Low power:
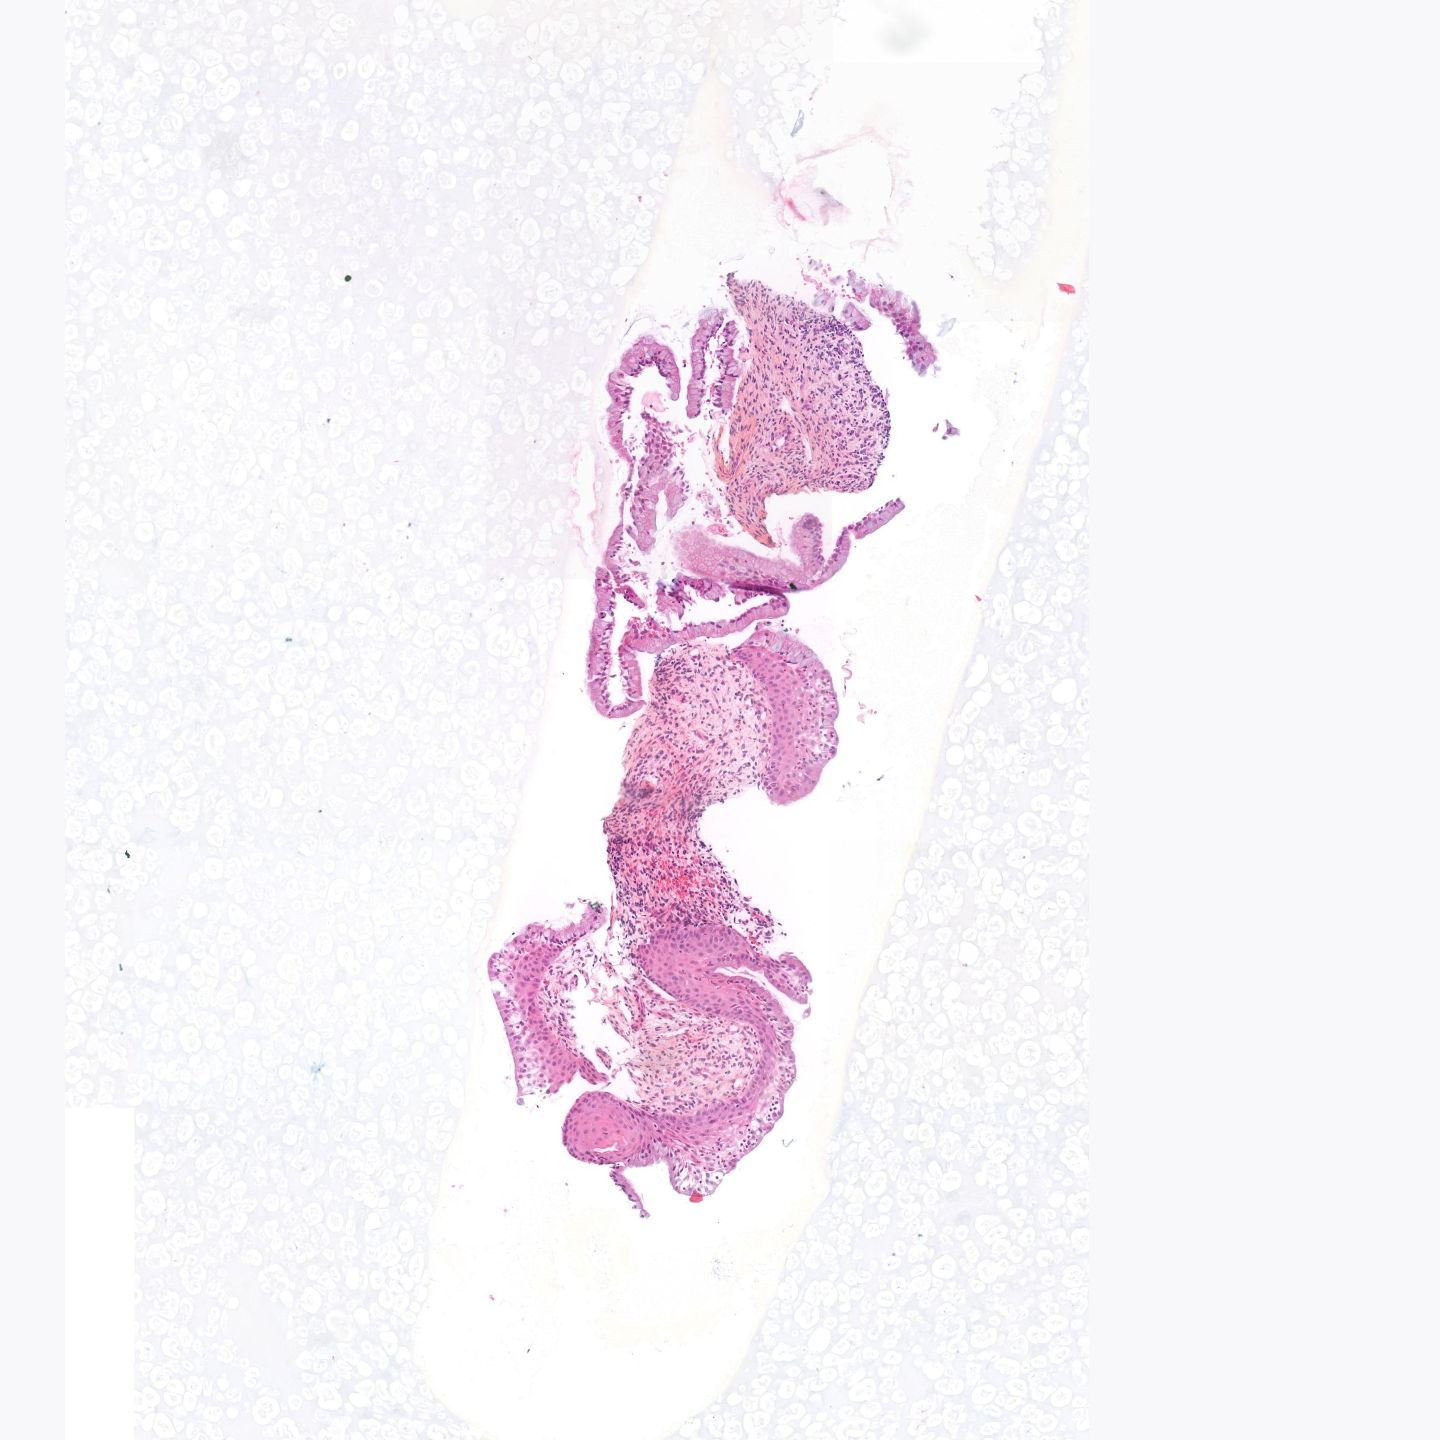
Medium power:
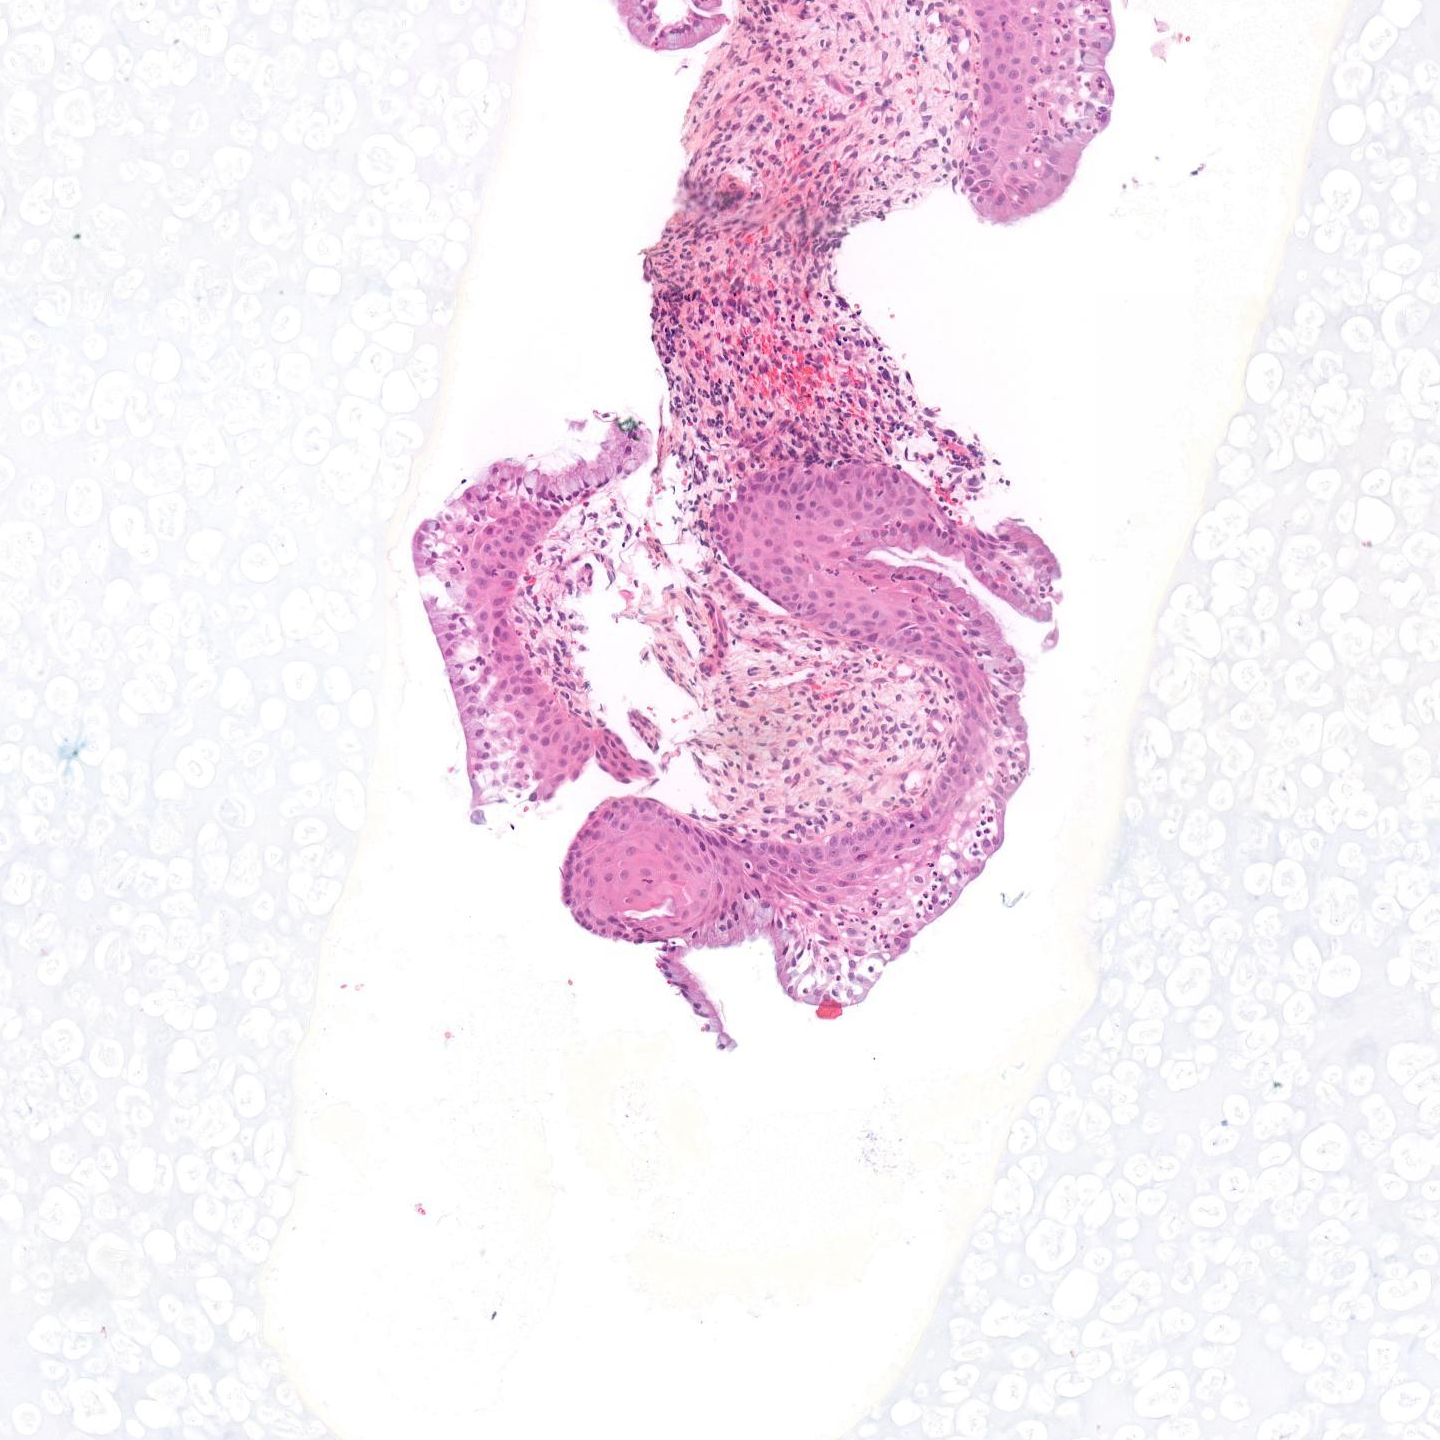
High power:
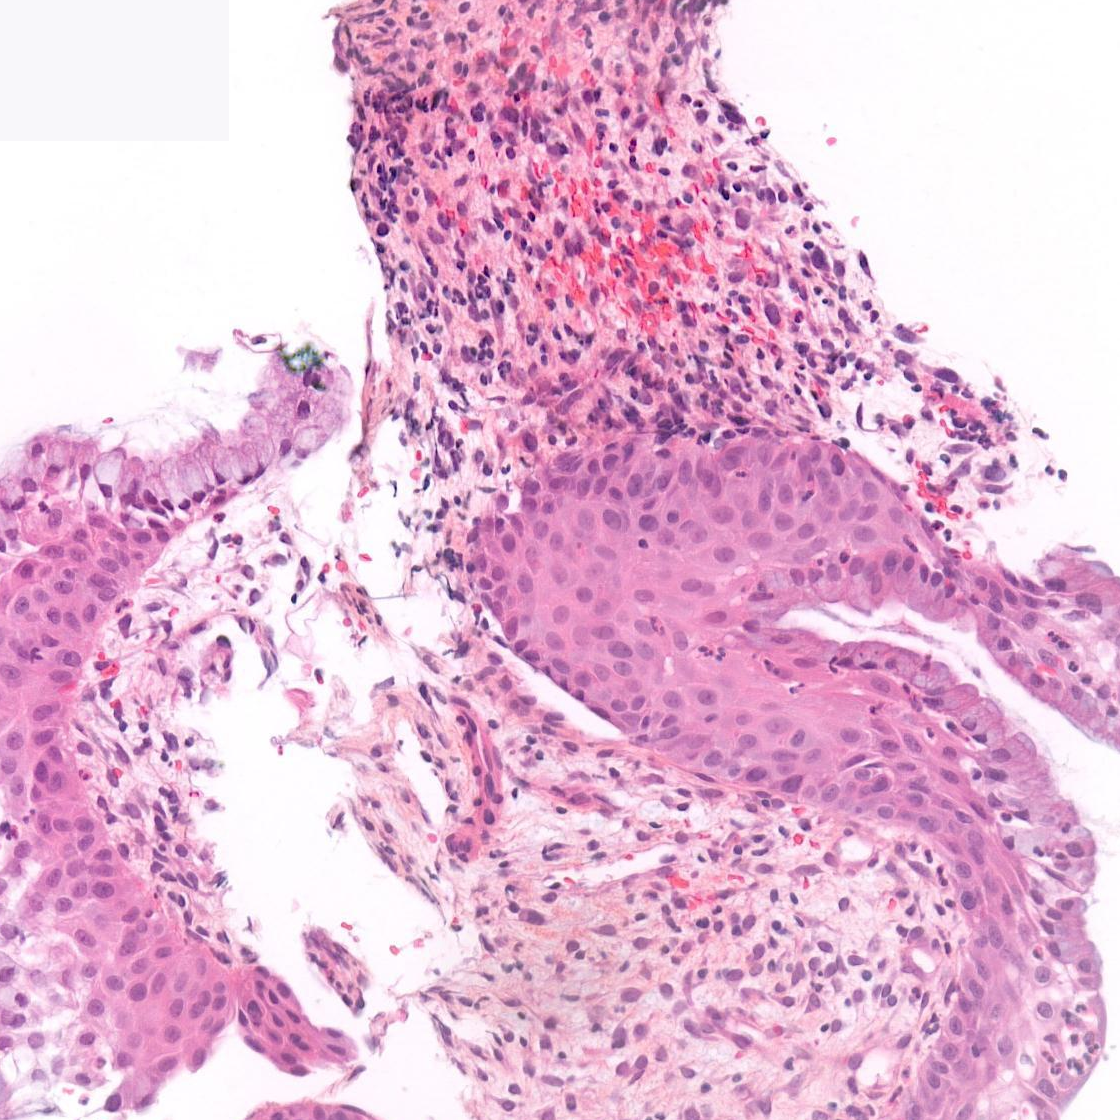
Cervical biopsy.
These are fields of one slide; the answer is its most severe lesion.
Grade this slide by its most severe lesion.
Benign.